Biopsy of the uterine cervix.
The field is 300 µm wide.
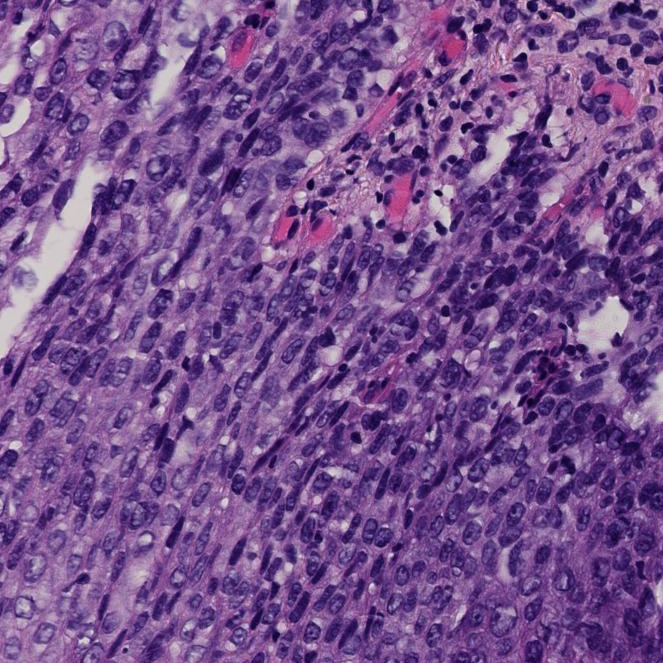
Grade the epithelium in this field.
HSIL (high-grade squamous intraepithelial lesion).